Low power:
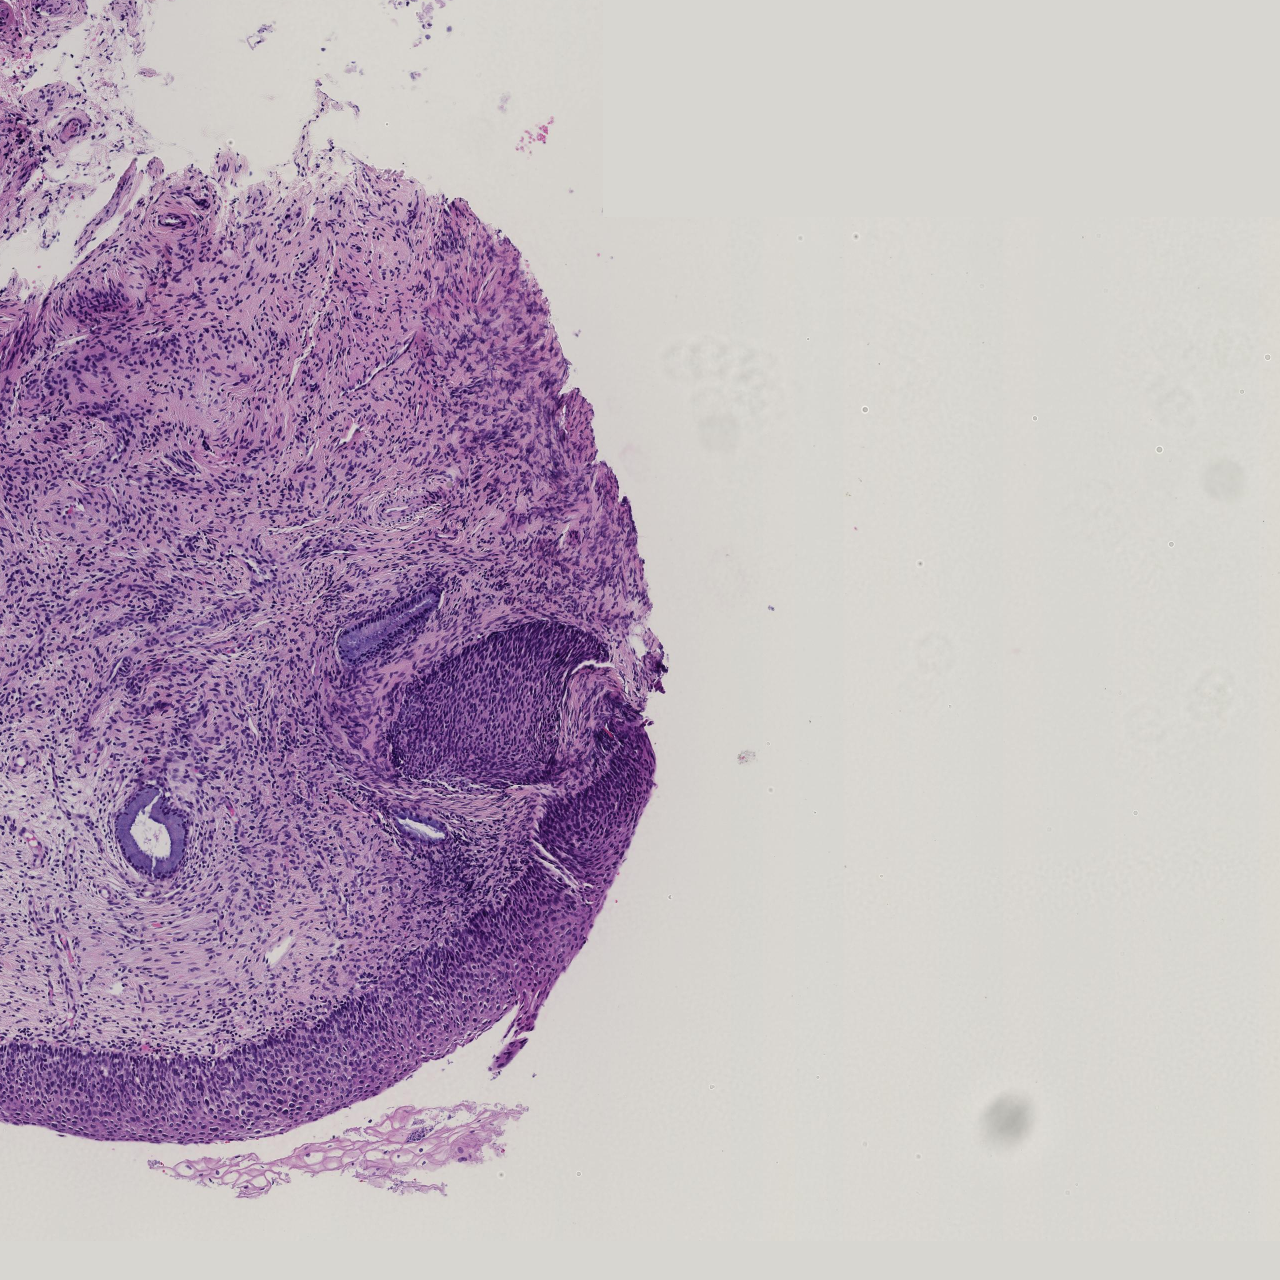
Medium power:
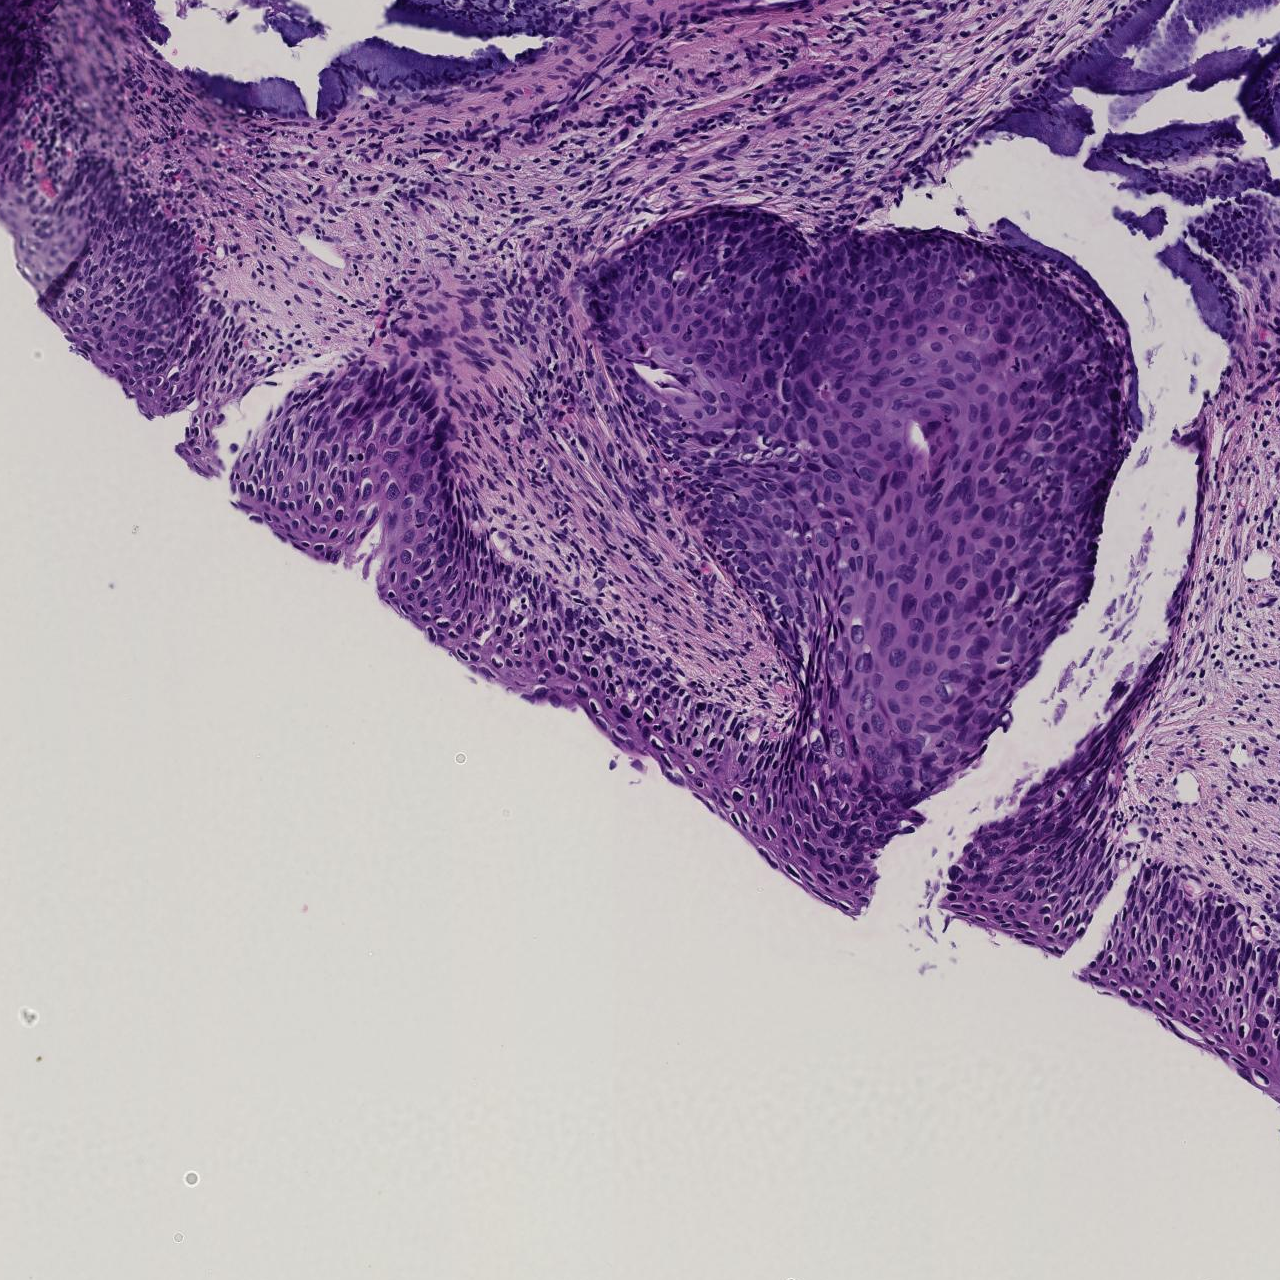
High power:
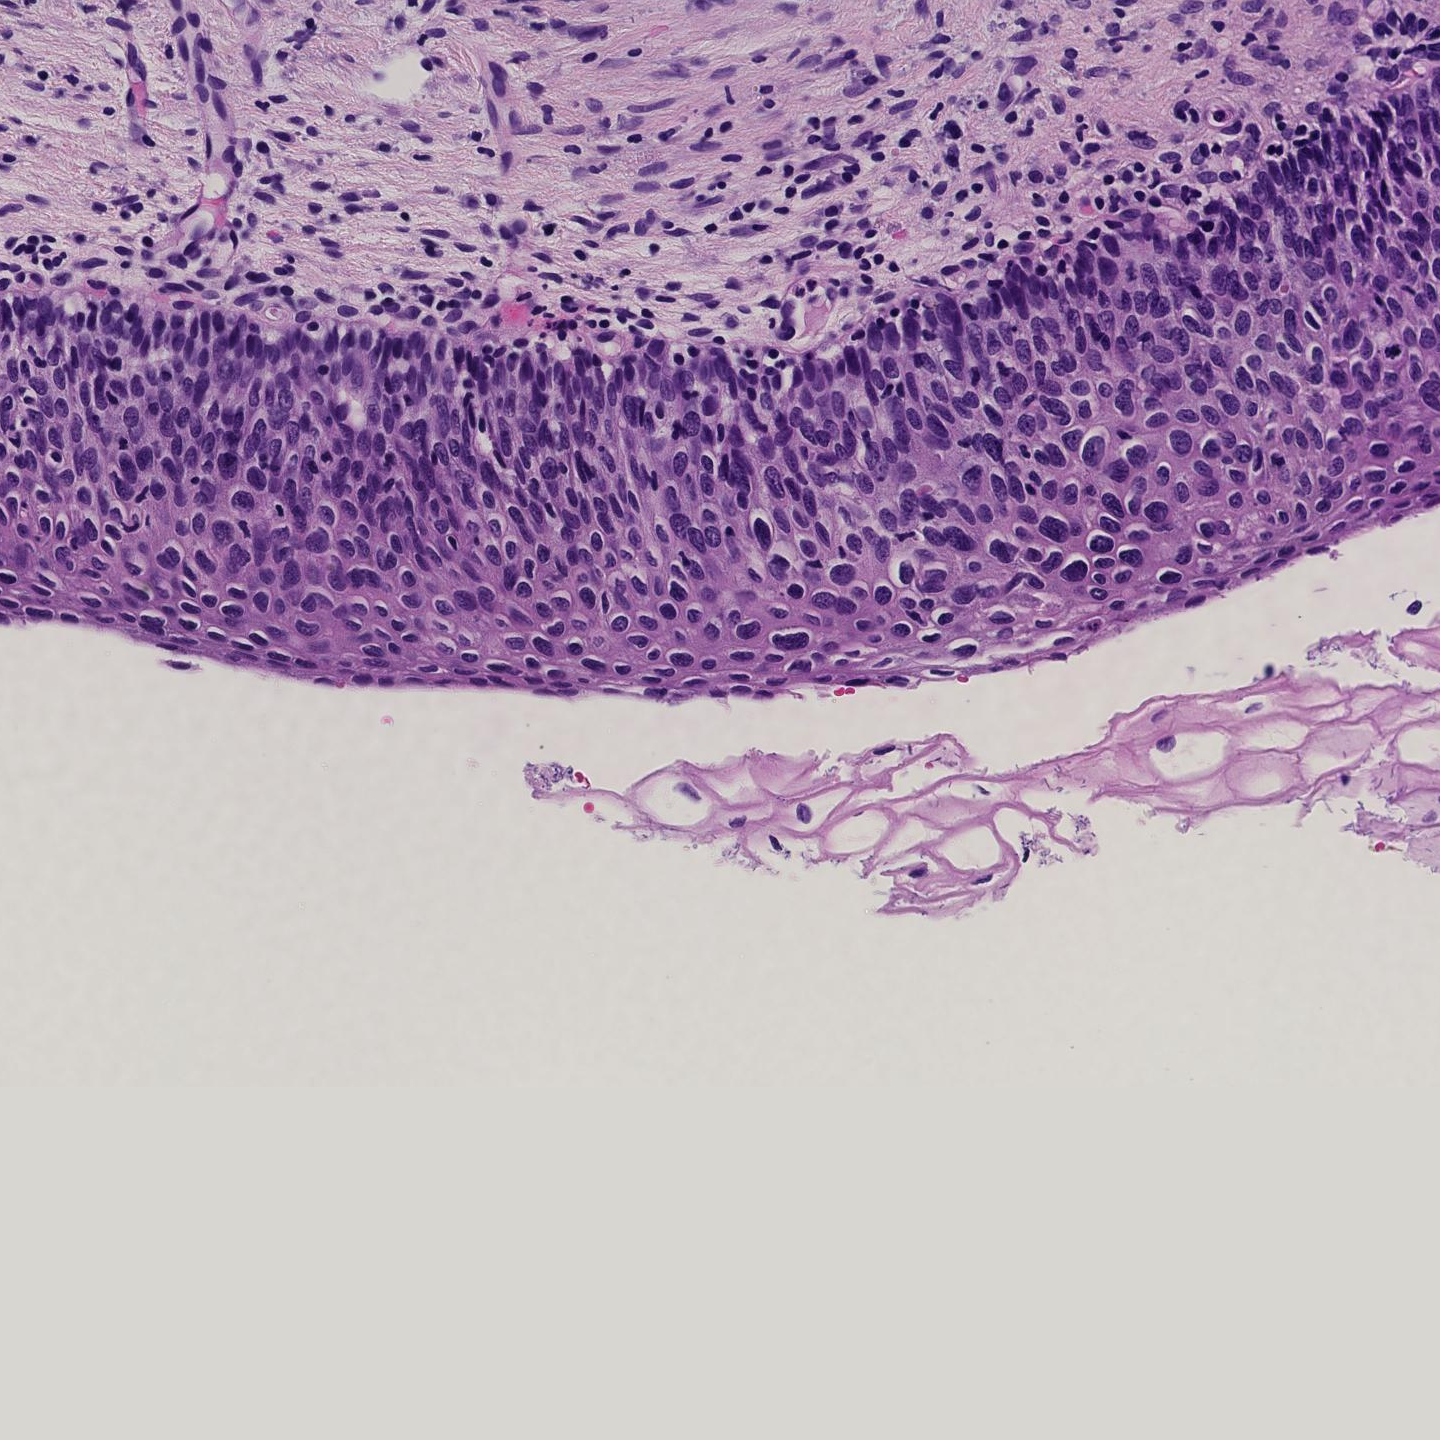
Cervical biopsy.
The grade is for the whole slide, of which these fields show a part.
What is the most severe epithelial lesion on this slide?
HSIL (high-grade squamous intraepithelial lesion).